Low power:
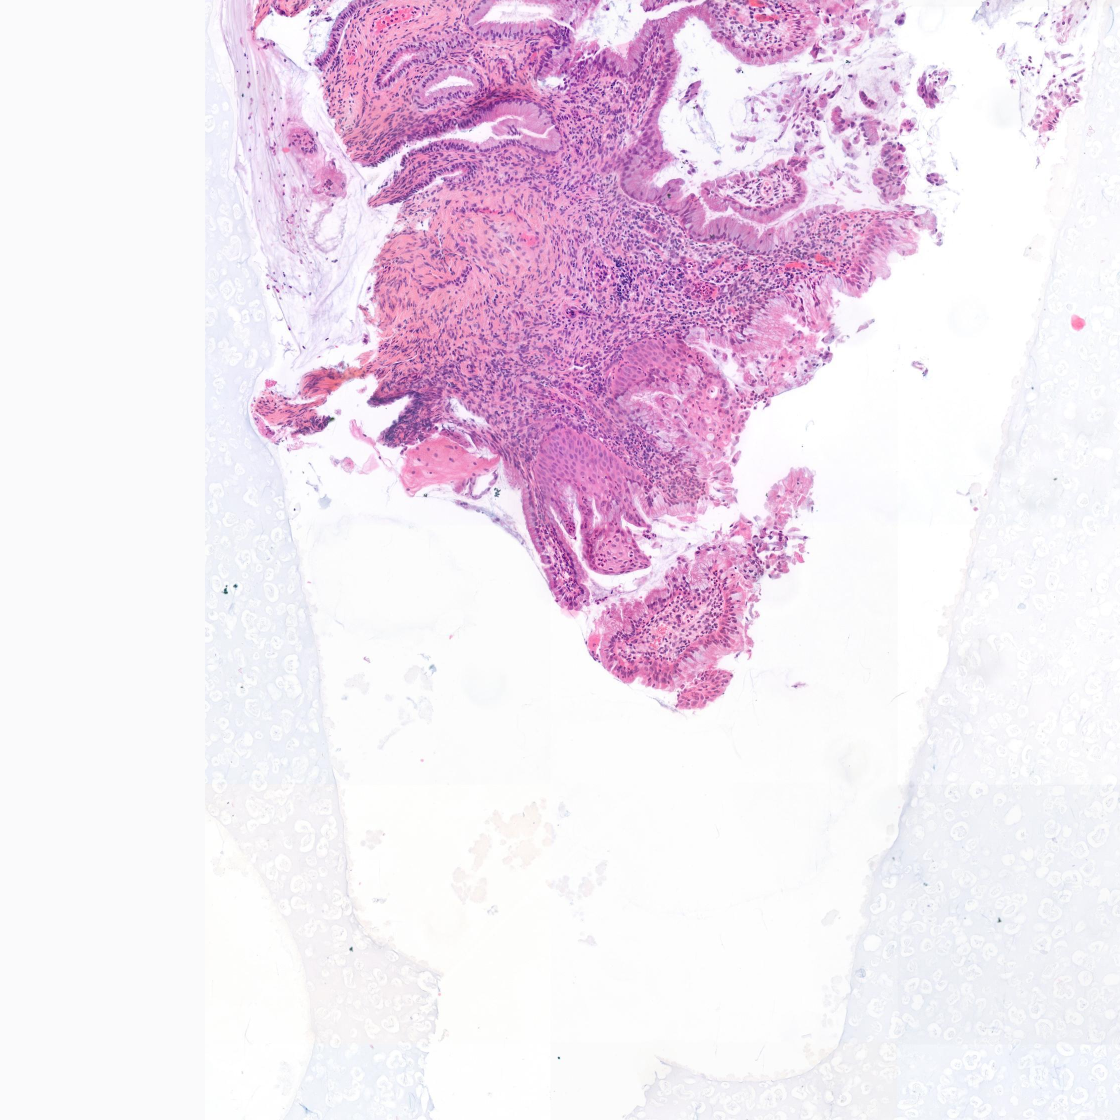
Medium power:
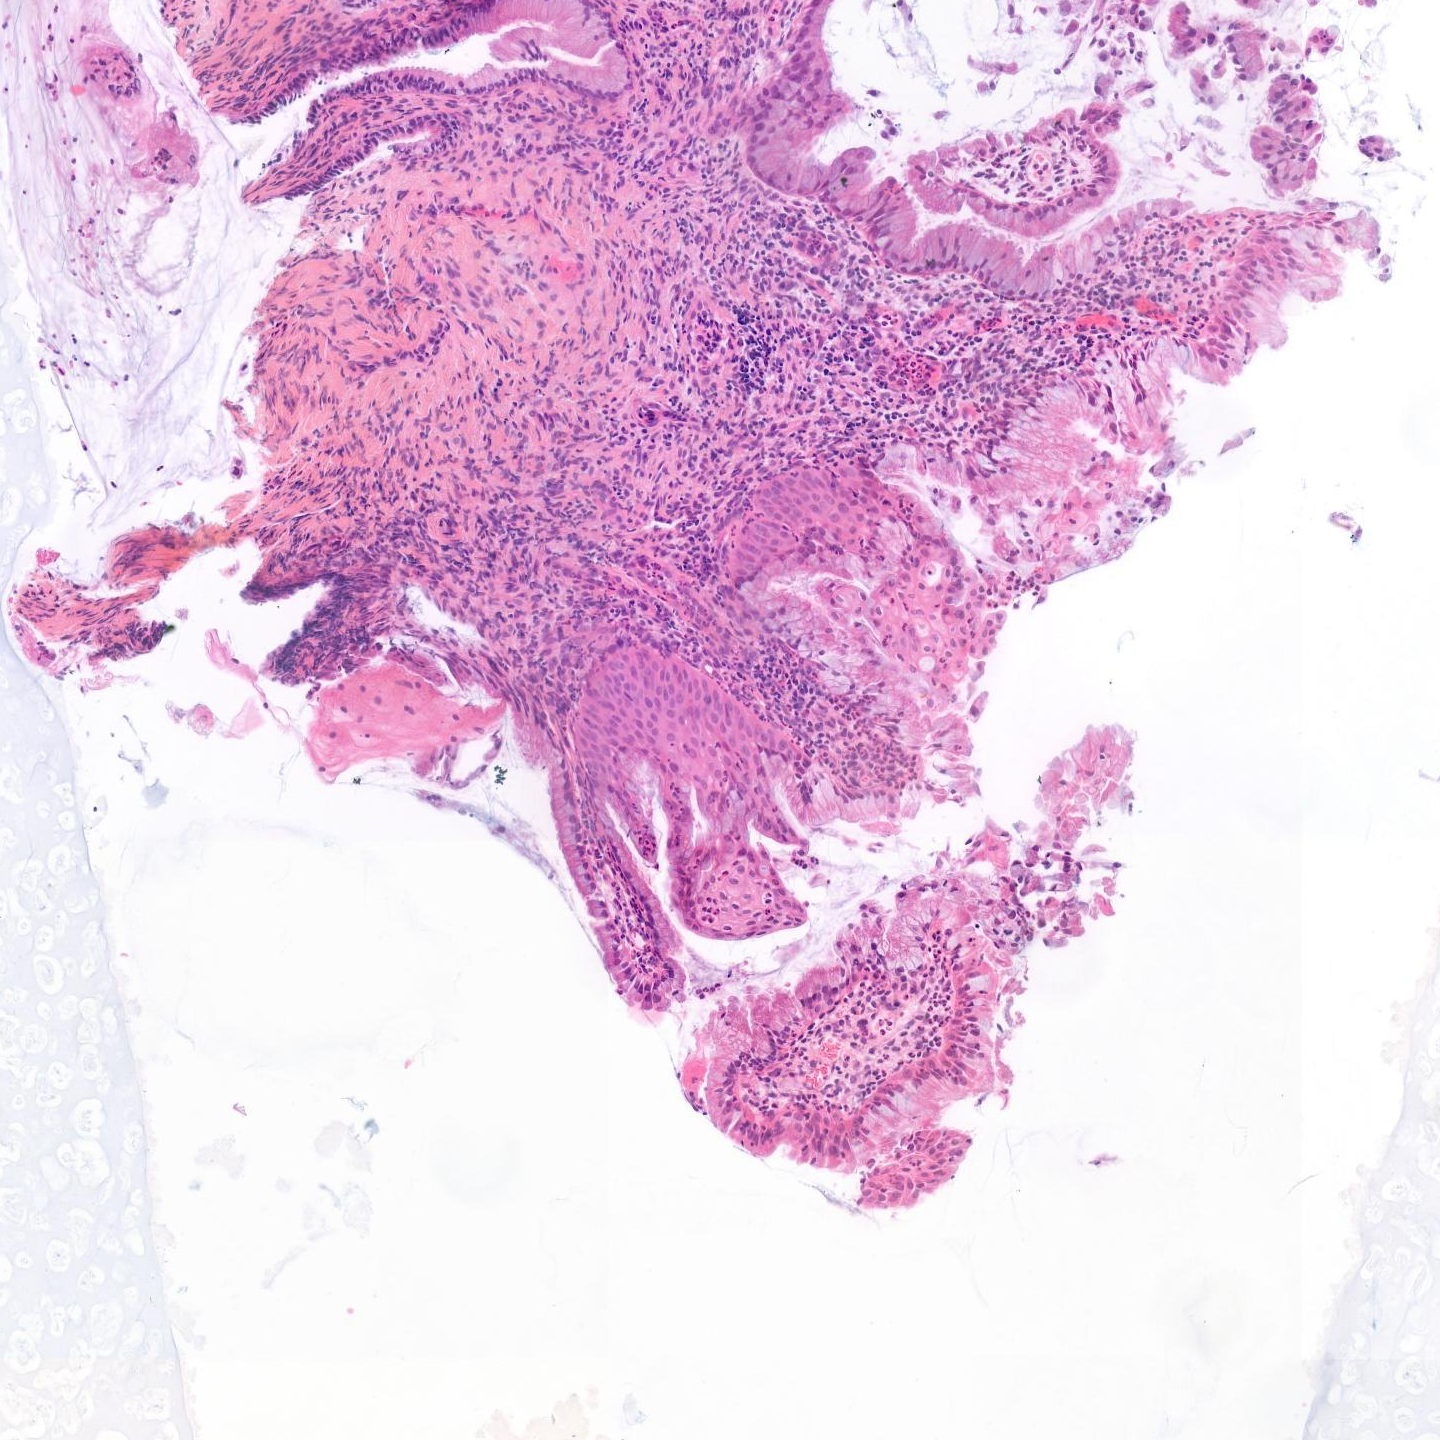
Biopsy of the uterine cervix.
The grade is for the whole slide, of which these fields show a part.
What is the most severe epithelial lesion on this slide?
Benign (normal or subnormal).